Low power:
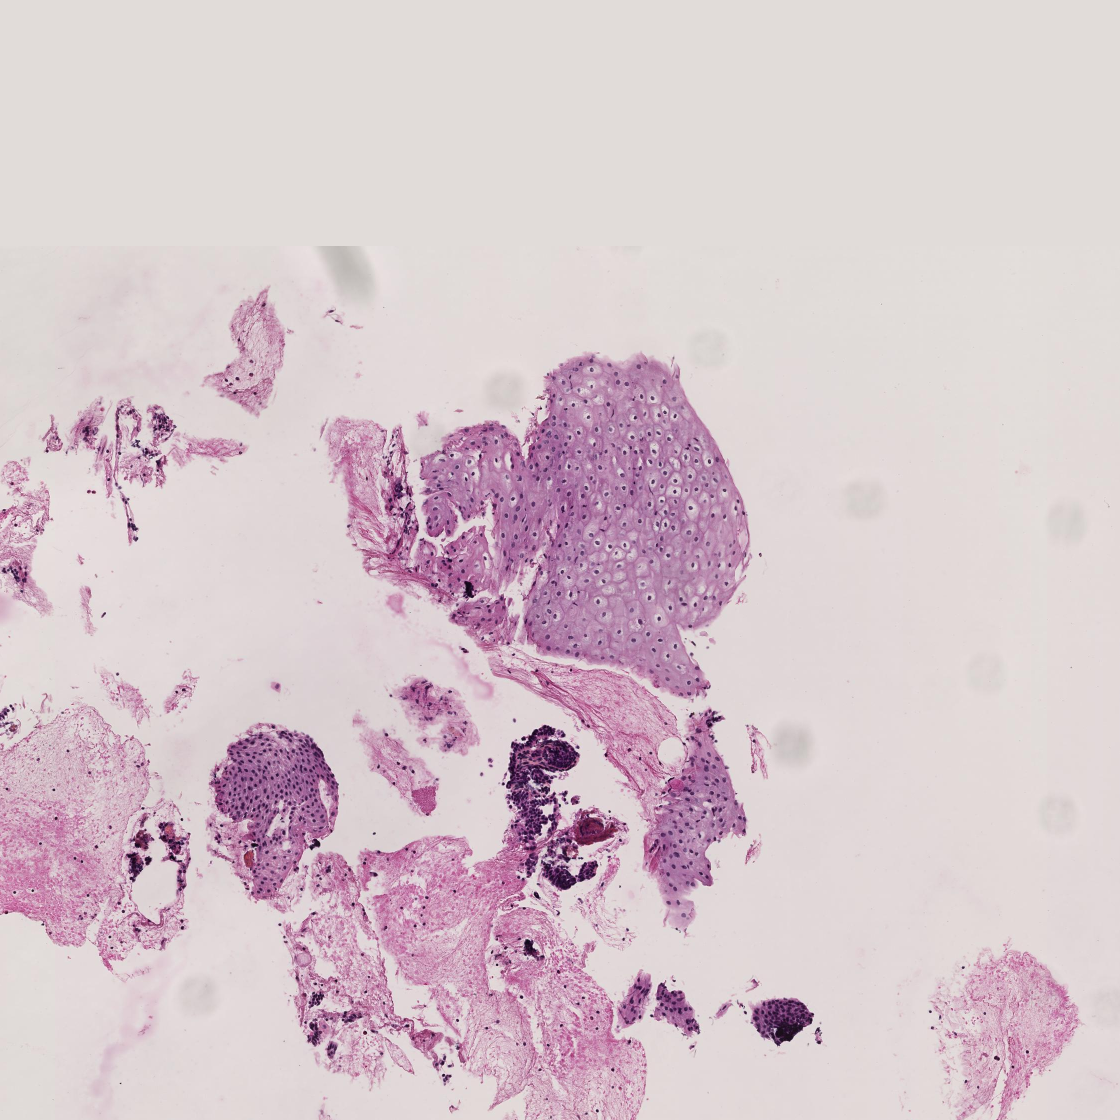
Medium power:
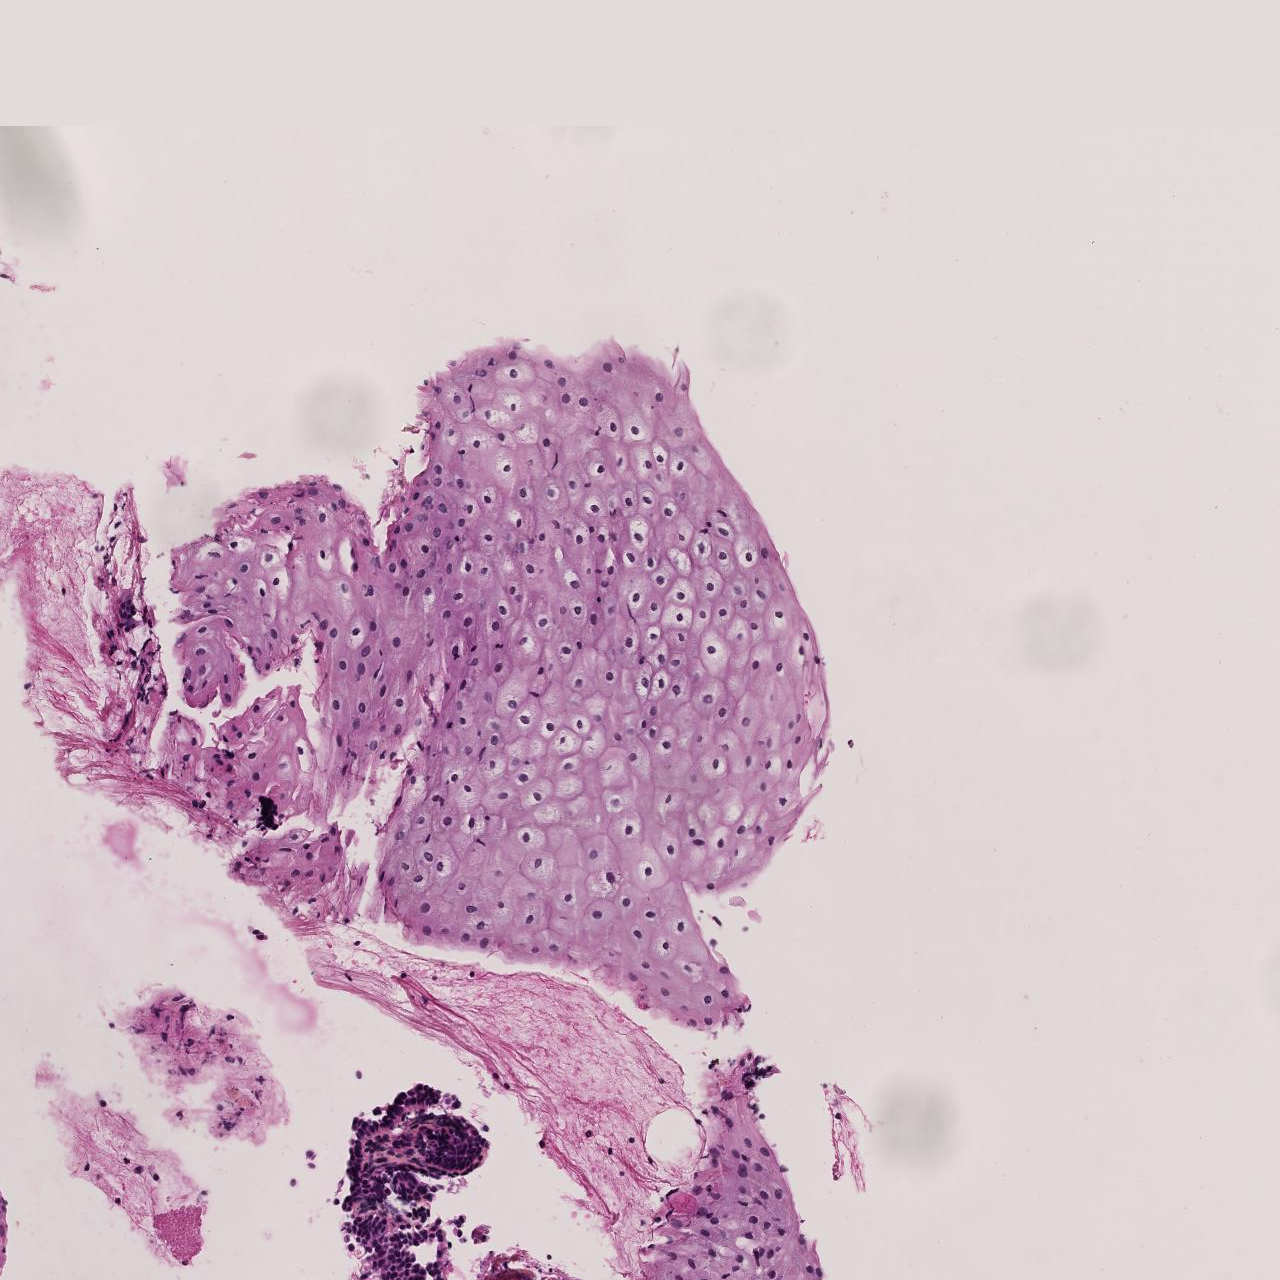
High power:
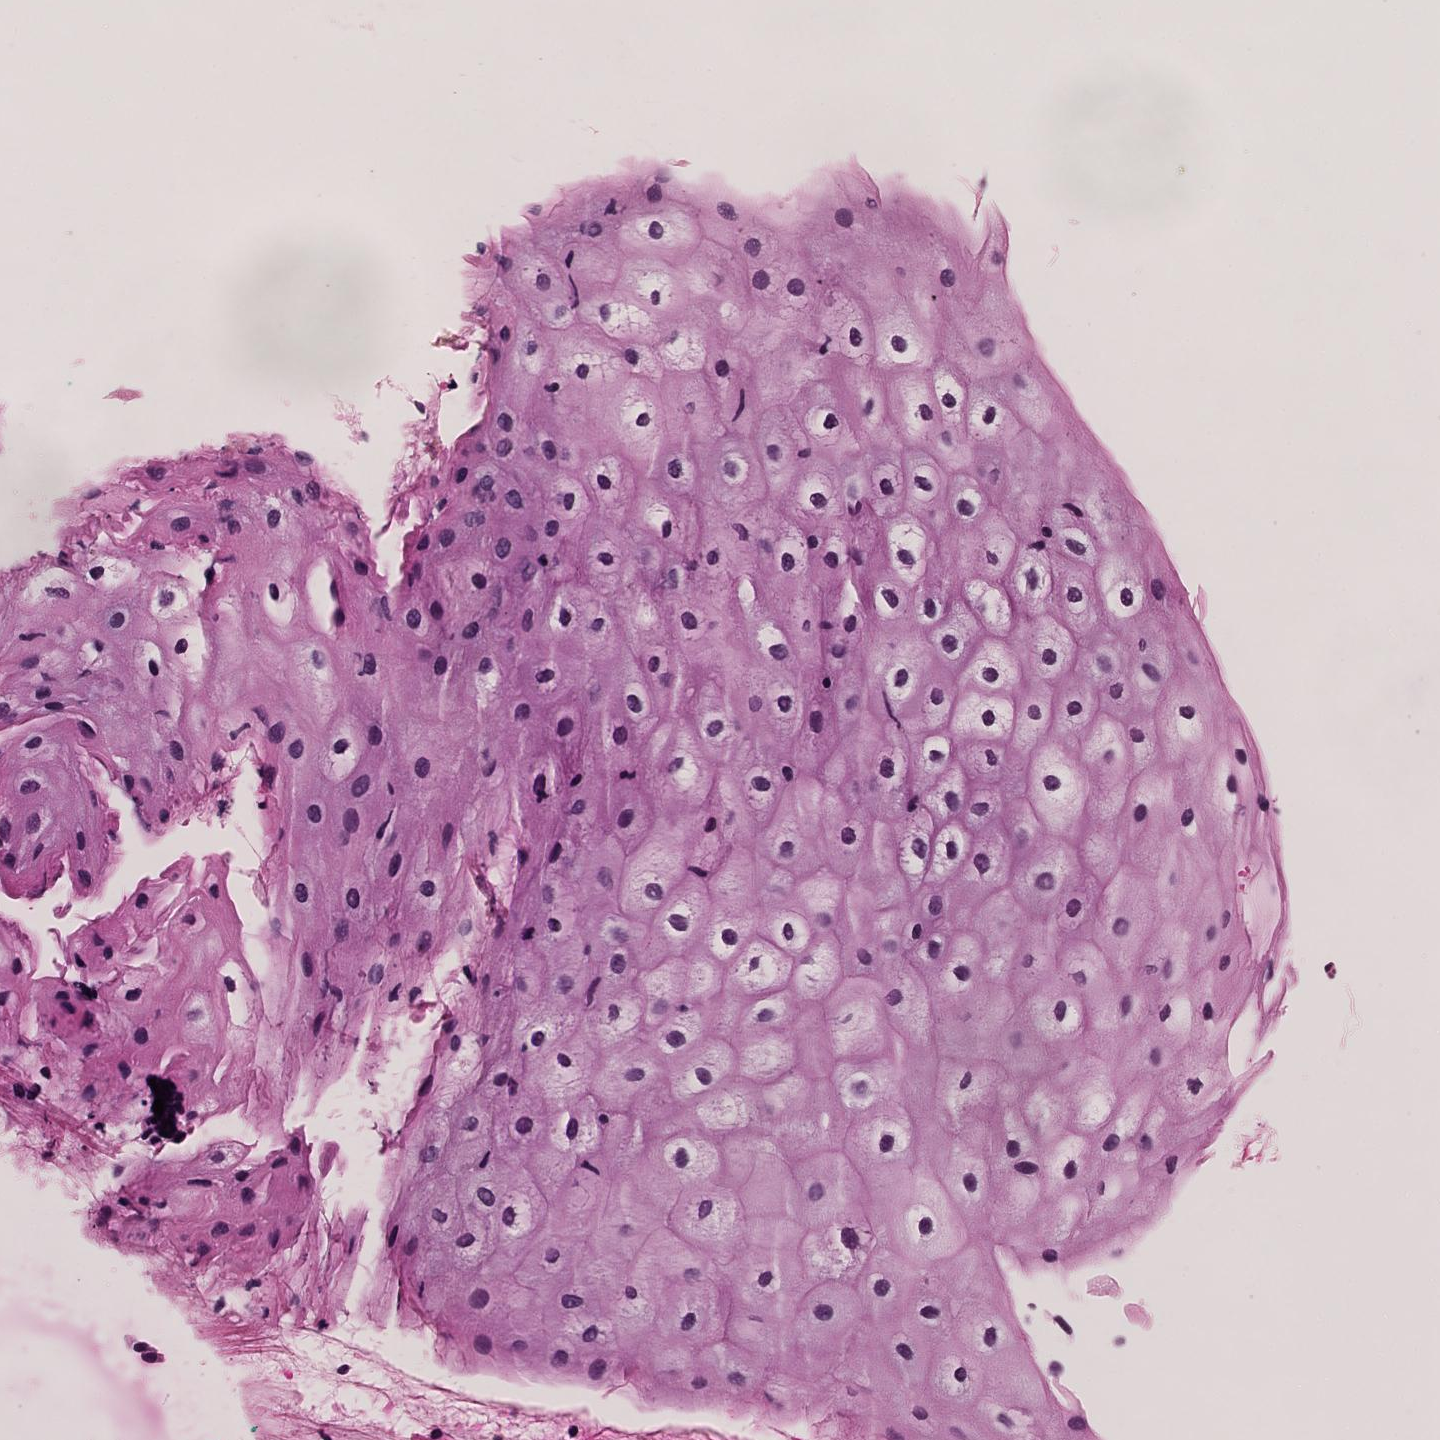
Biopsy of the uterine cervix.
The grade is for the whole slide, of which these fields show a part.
Slide grade: low-grade squamous intraepithelial lesion.